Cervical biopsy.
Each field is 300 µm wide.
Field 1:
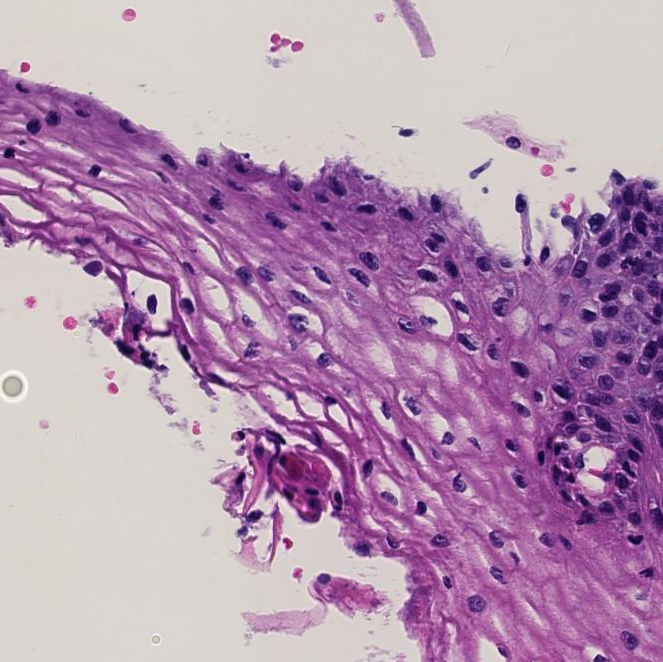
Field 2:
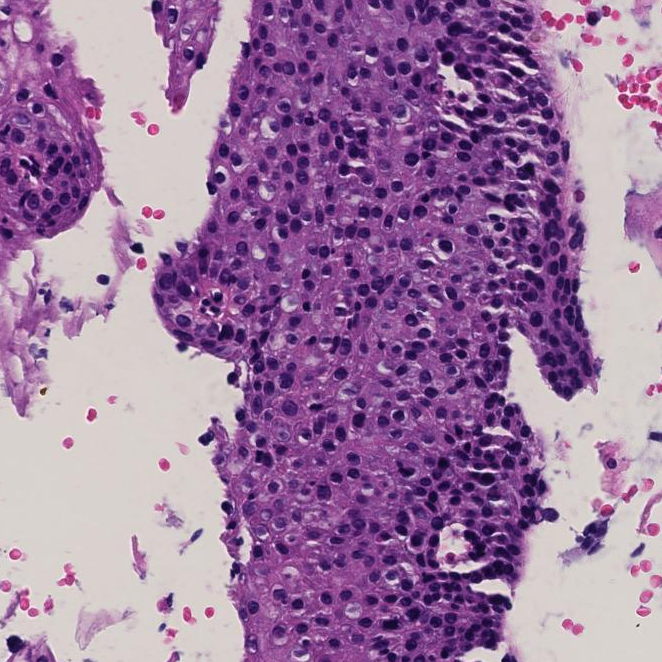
Field 1: LSIL (low-grade squamous intraepithelial lesion).
Field 2: LSIL (low-grade squamous intraepithelial lesion).